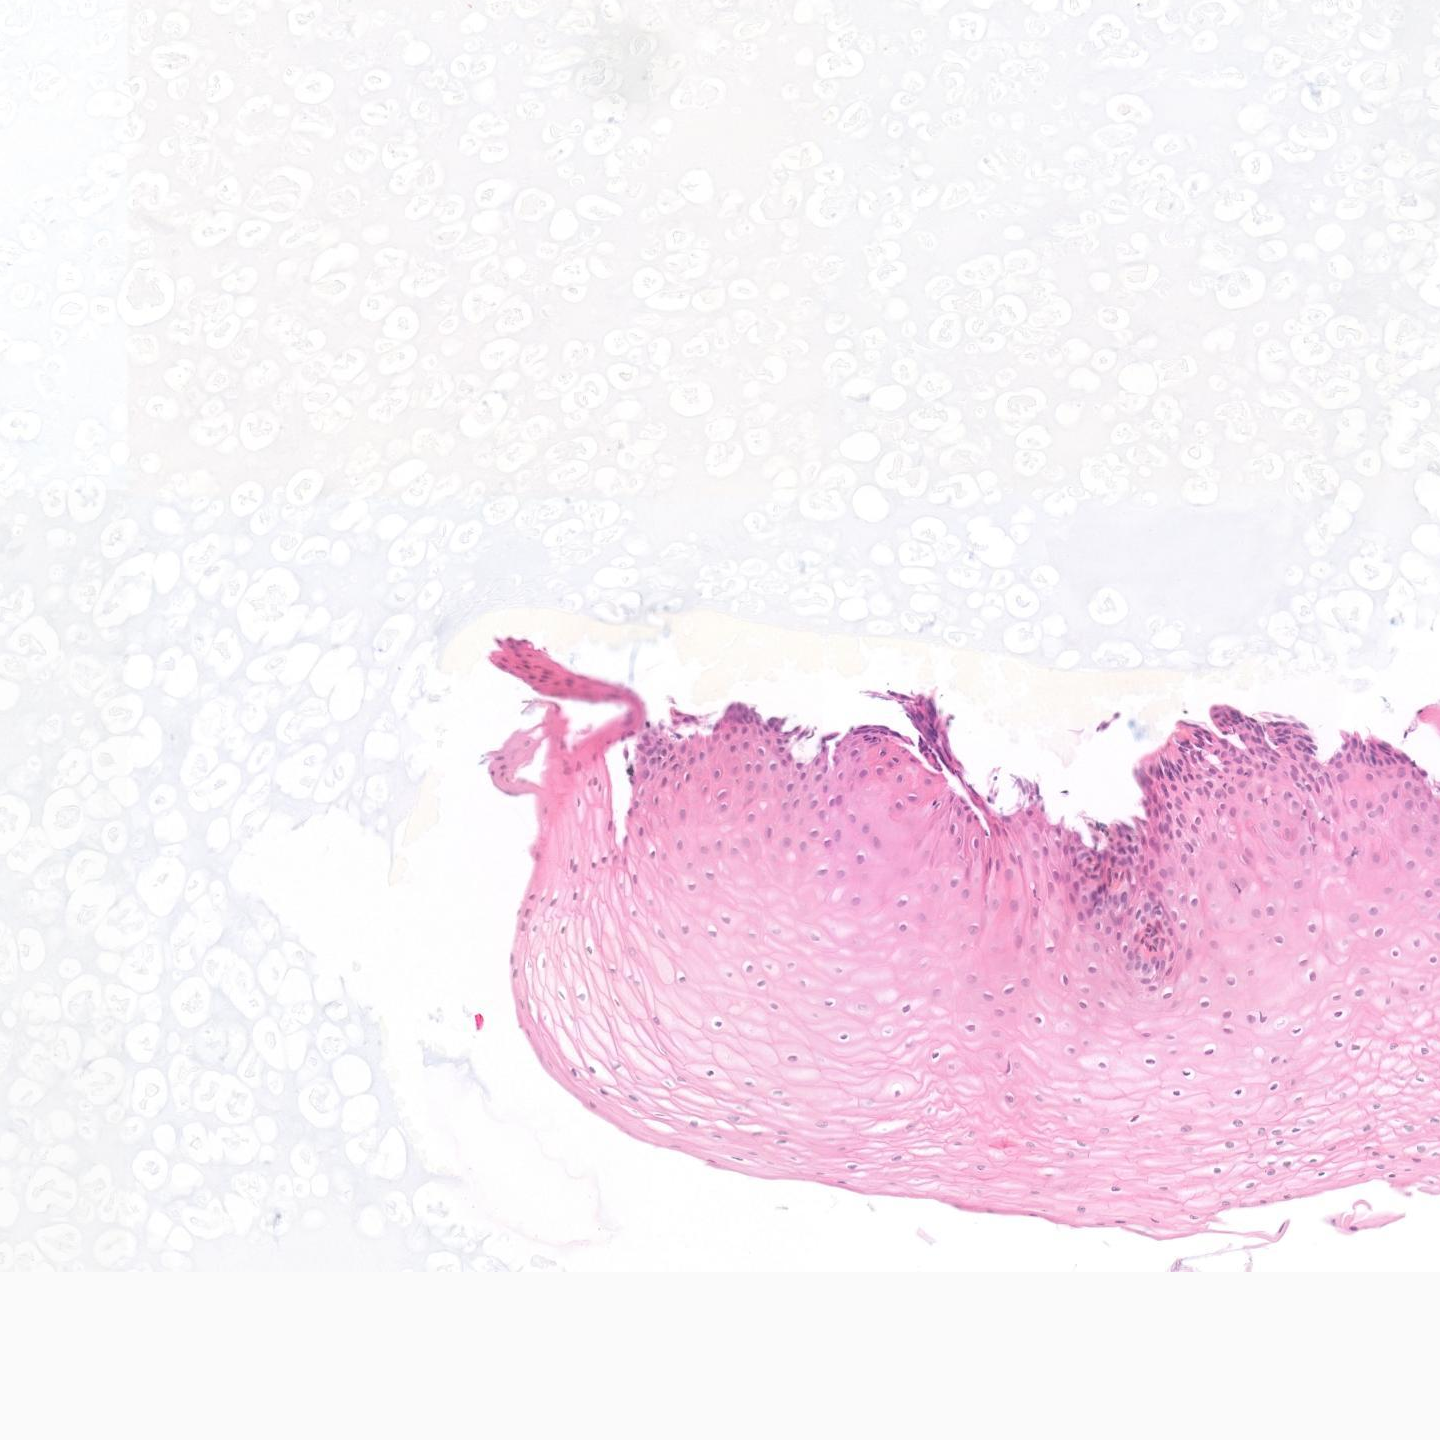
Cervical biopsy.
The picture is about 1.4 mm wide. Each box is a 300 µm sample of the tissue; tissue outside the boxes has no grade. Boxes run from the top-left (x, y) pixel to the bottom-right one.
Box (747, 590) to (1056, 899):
Benign.